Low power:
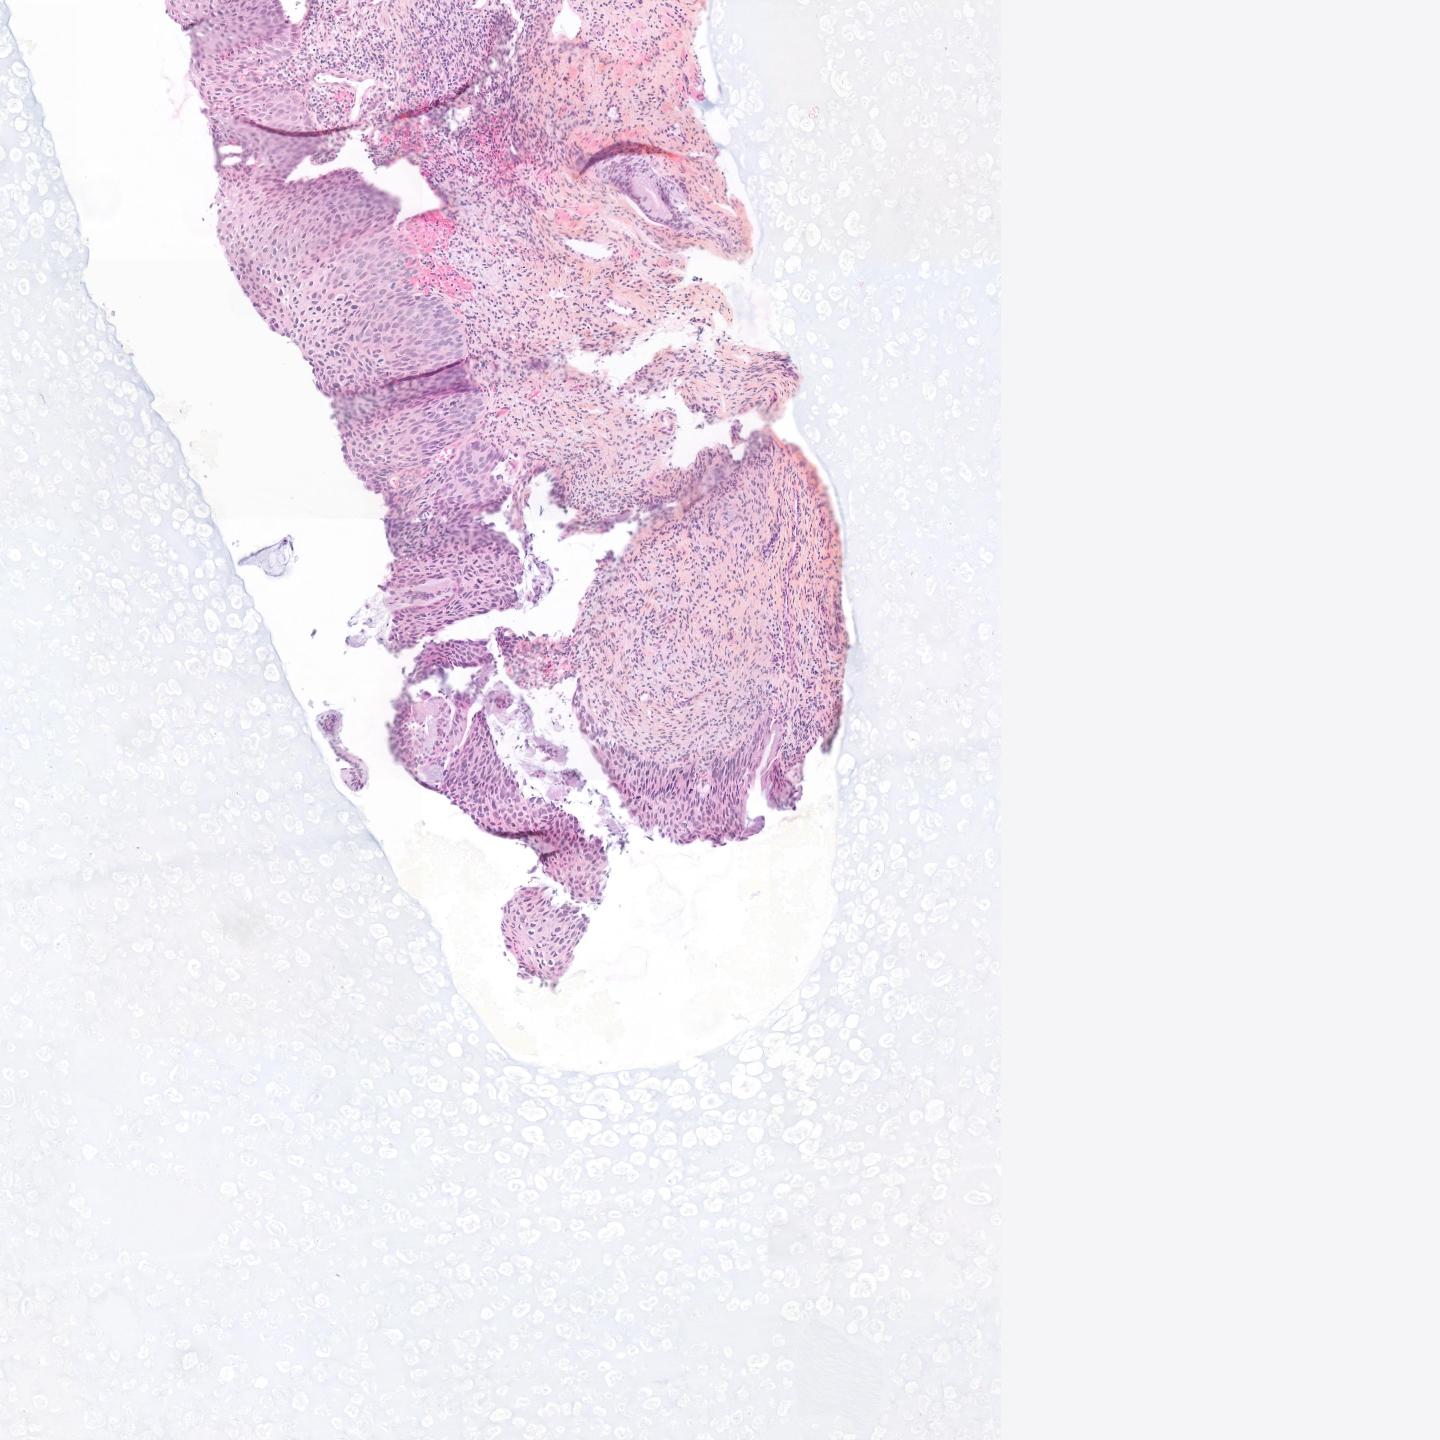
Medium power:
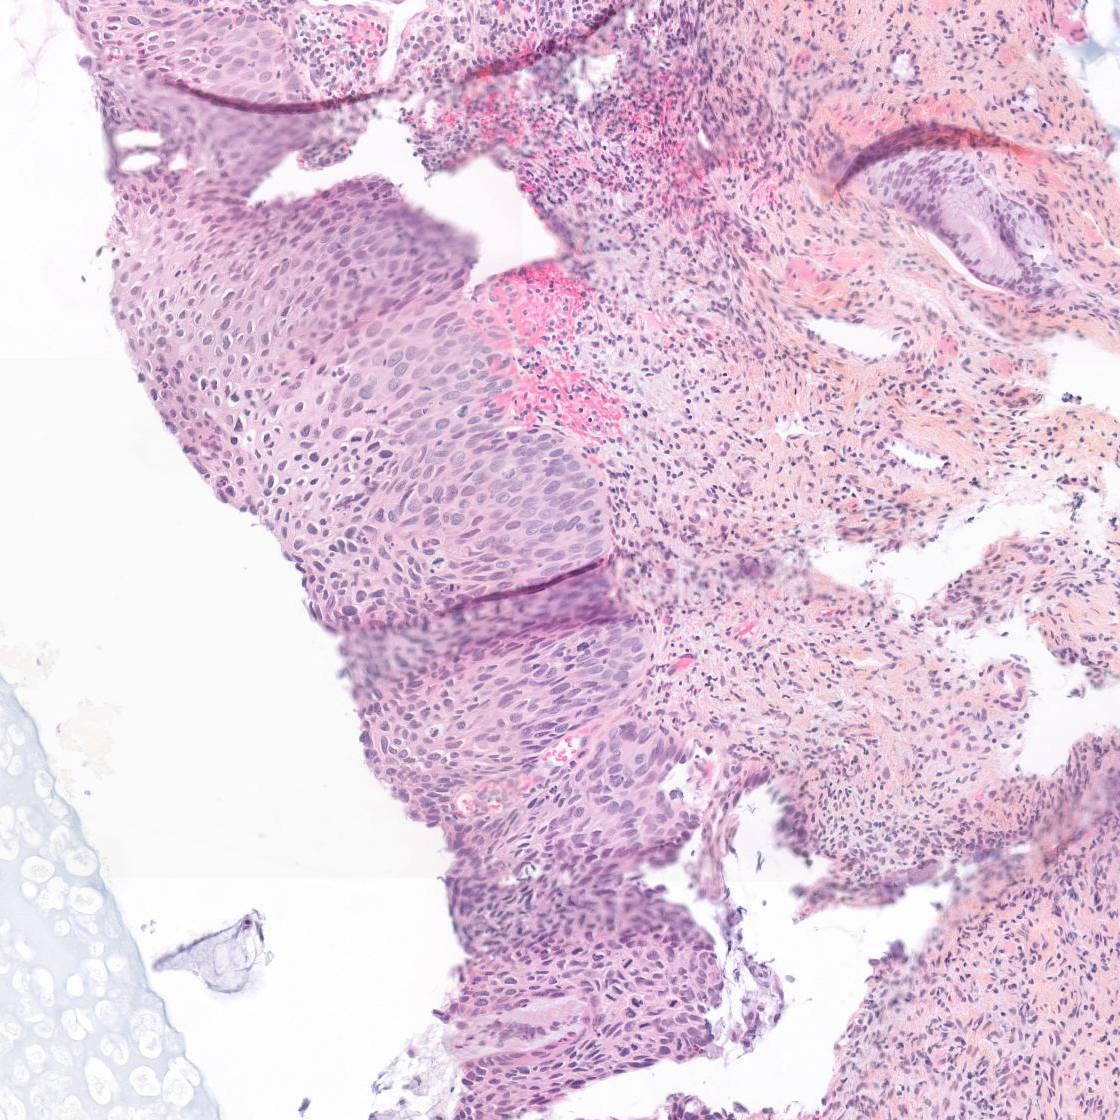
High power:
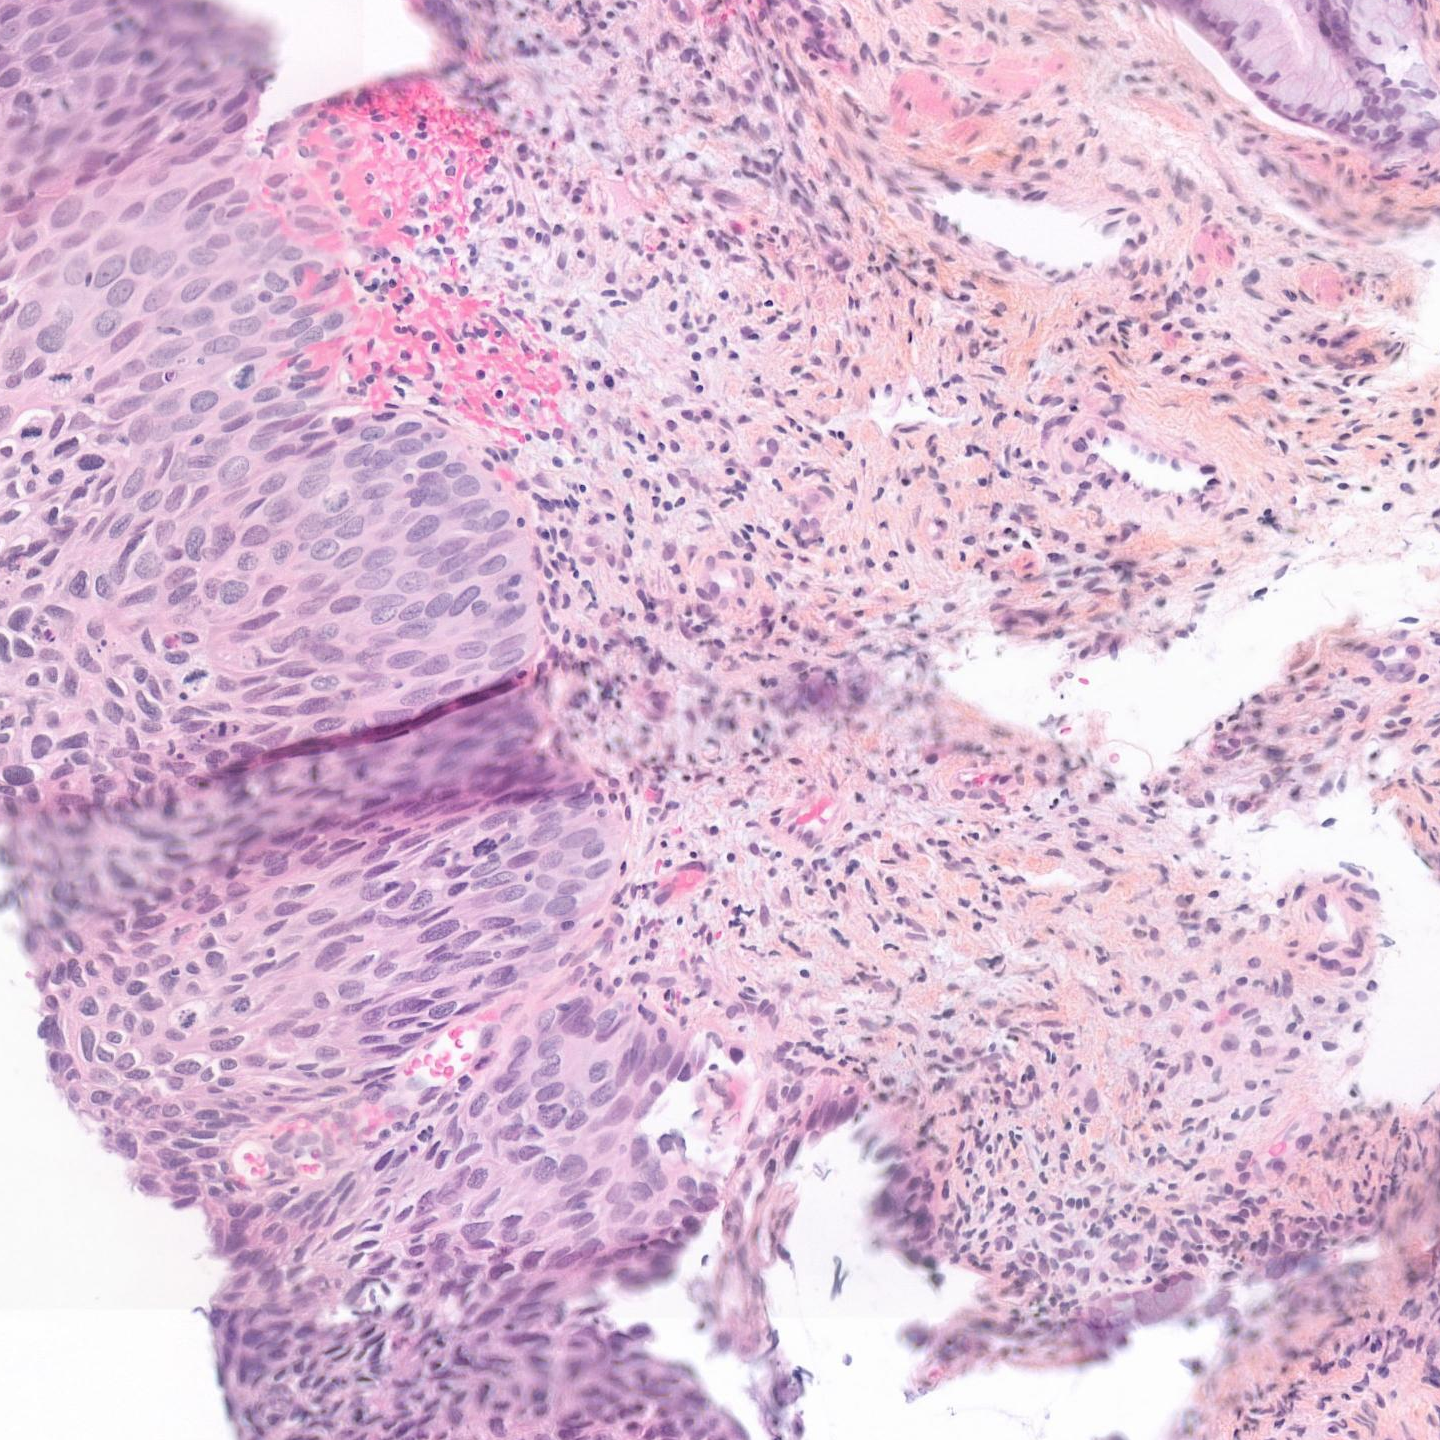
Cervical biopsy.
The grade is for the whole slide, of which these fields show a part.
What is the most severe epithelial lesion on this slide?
Slide grade: HSIL (high-grade squamous intraepithelial lesion).